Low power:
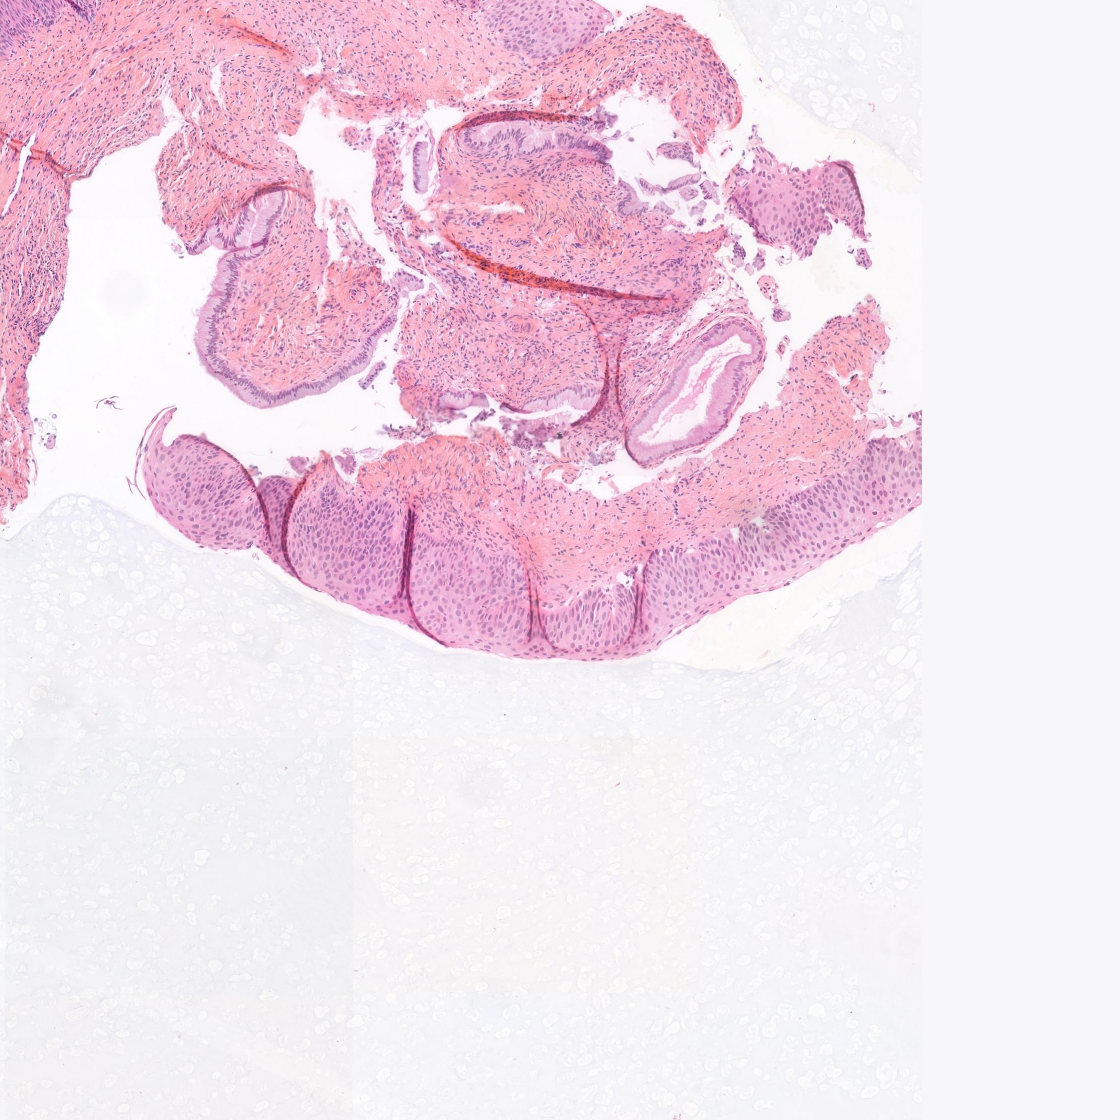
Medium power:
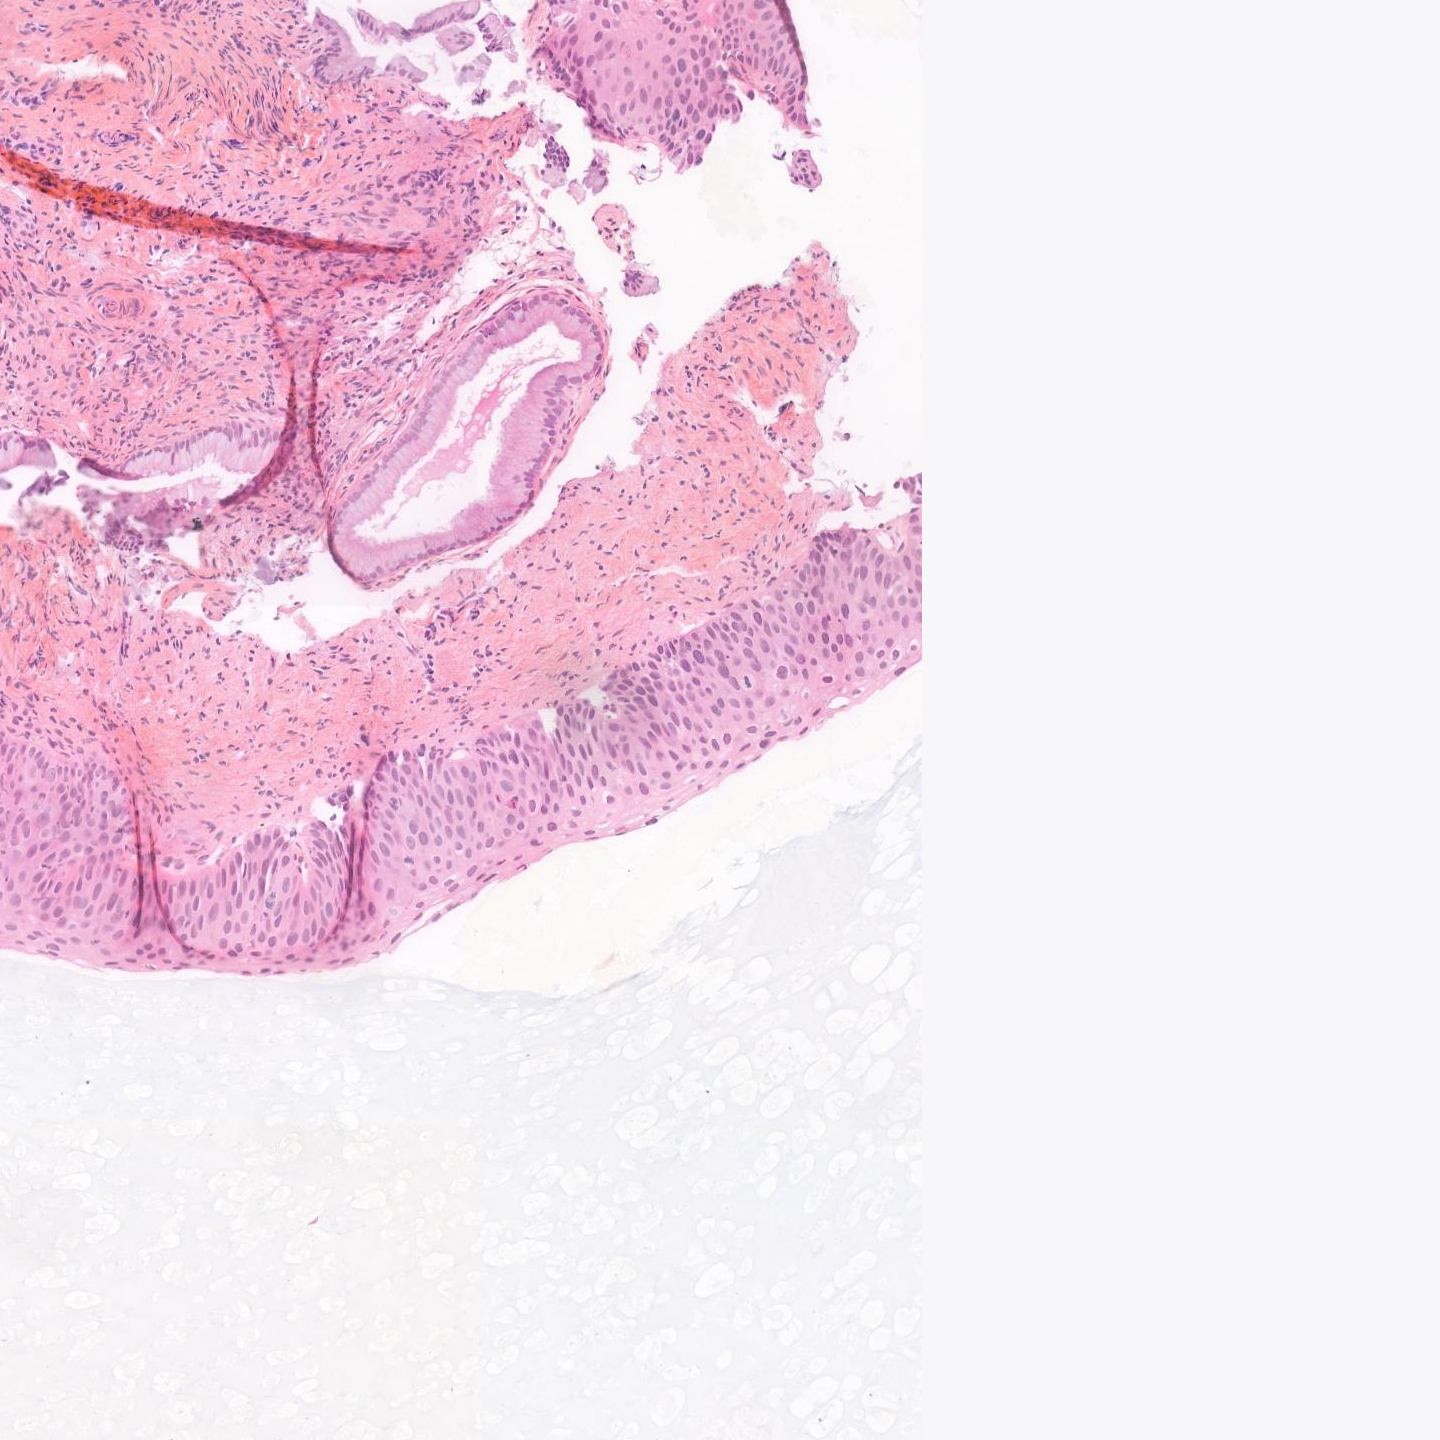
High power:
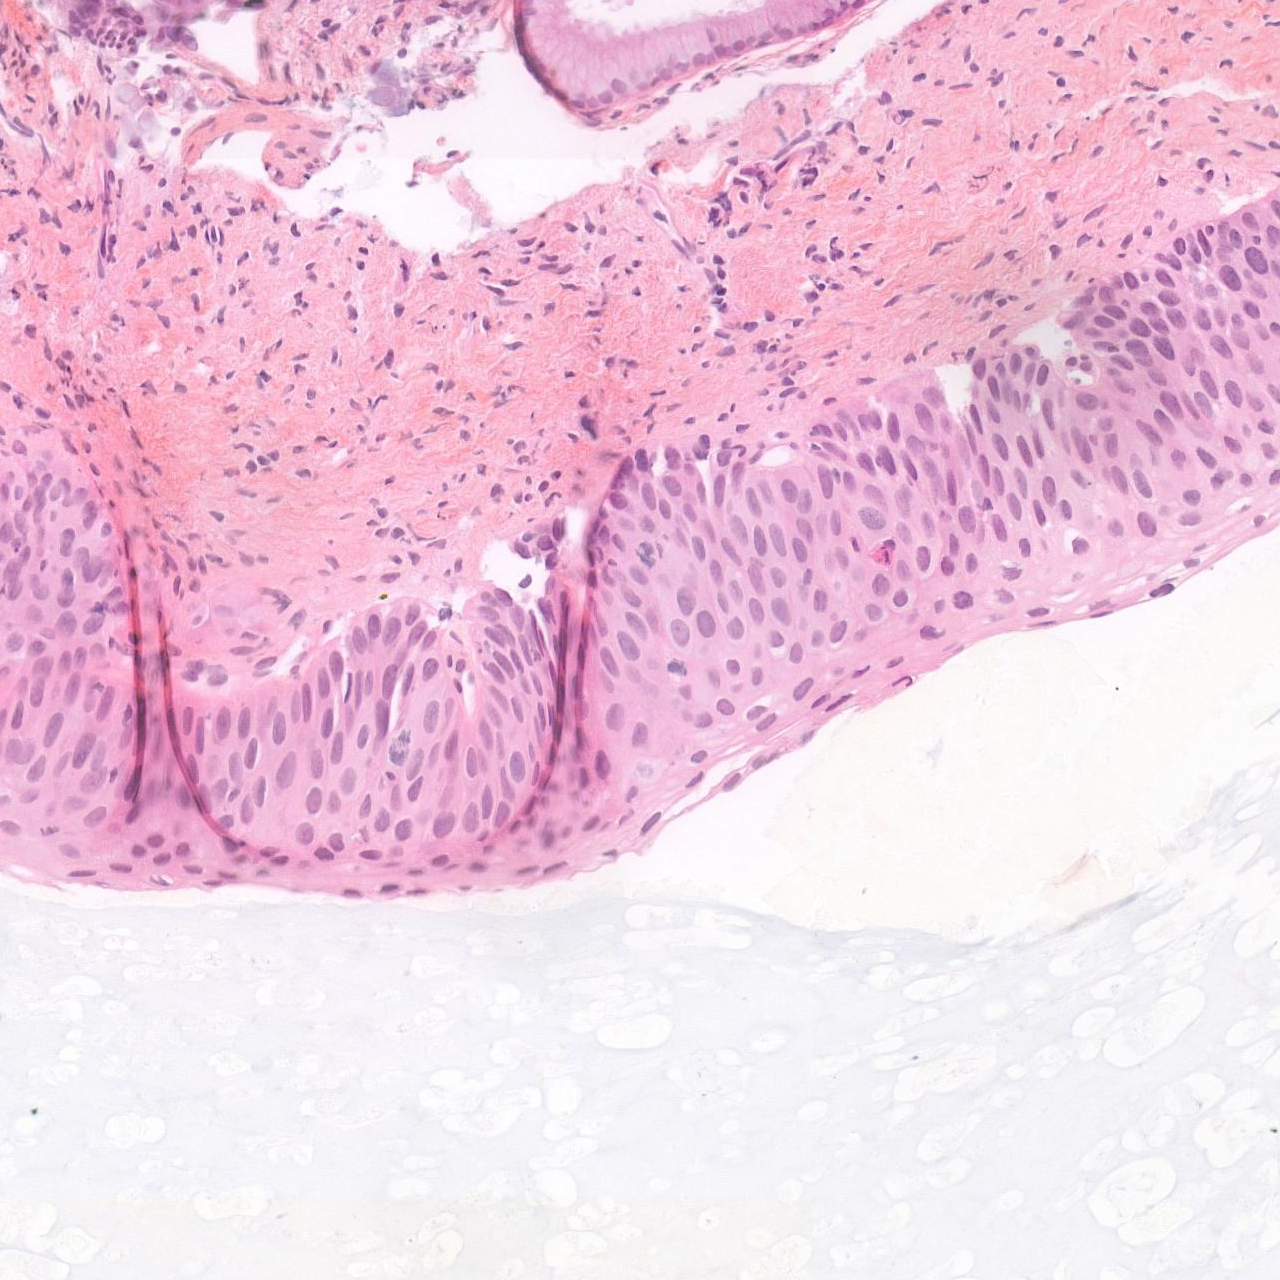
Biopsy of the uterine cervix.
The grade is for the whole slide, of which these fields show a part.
High-grade squamous intraepithelial lesion.